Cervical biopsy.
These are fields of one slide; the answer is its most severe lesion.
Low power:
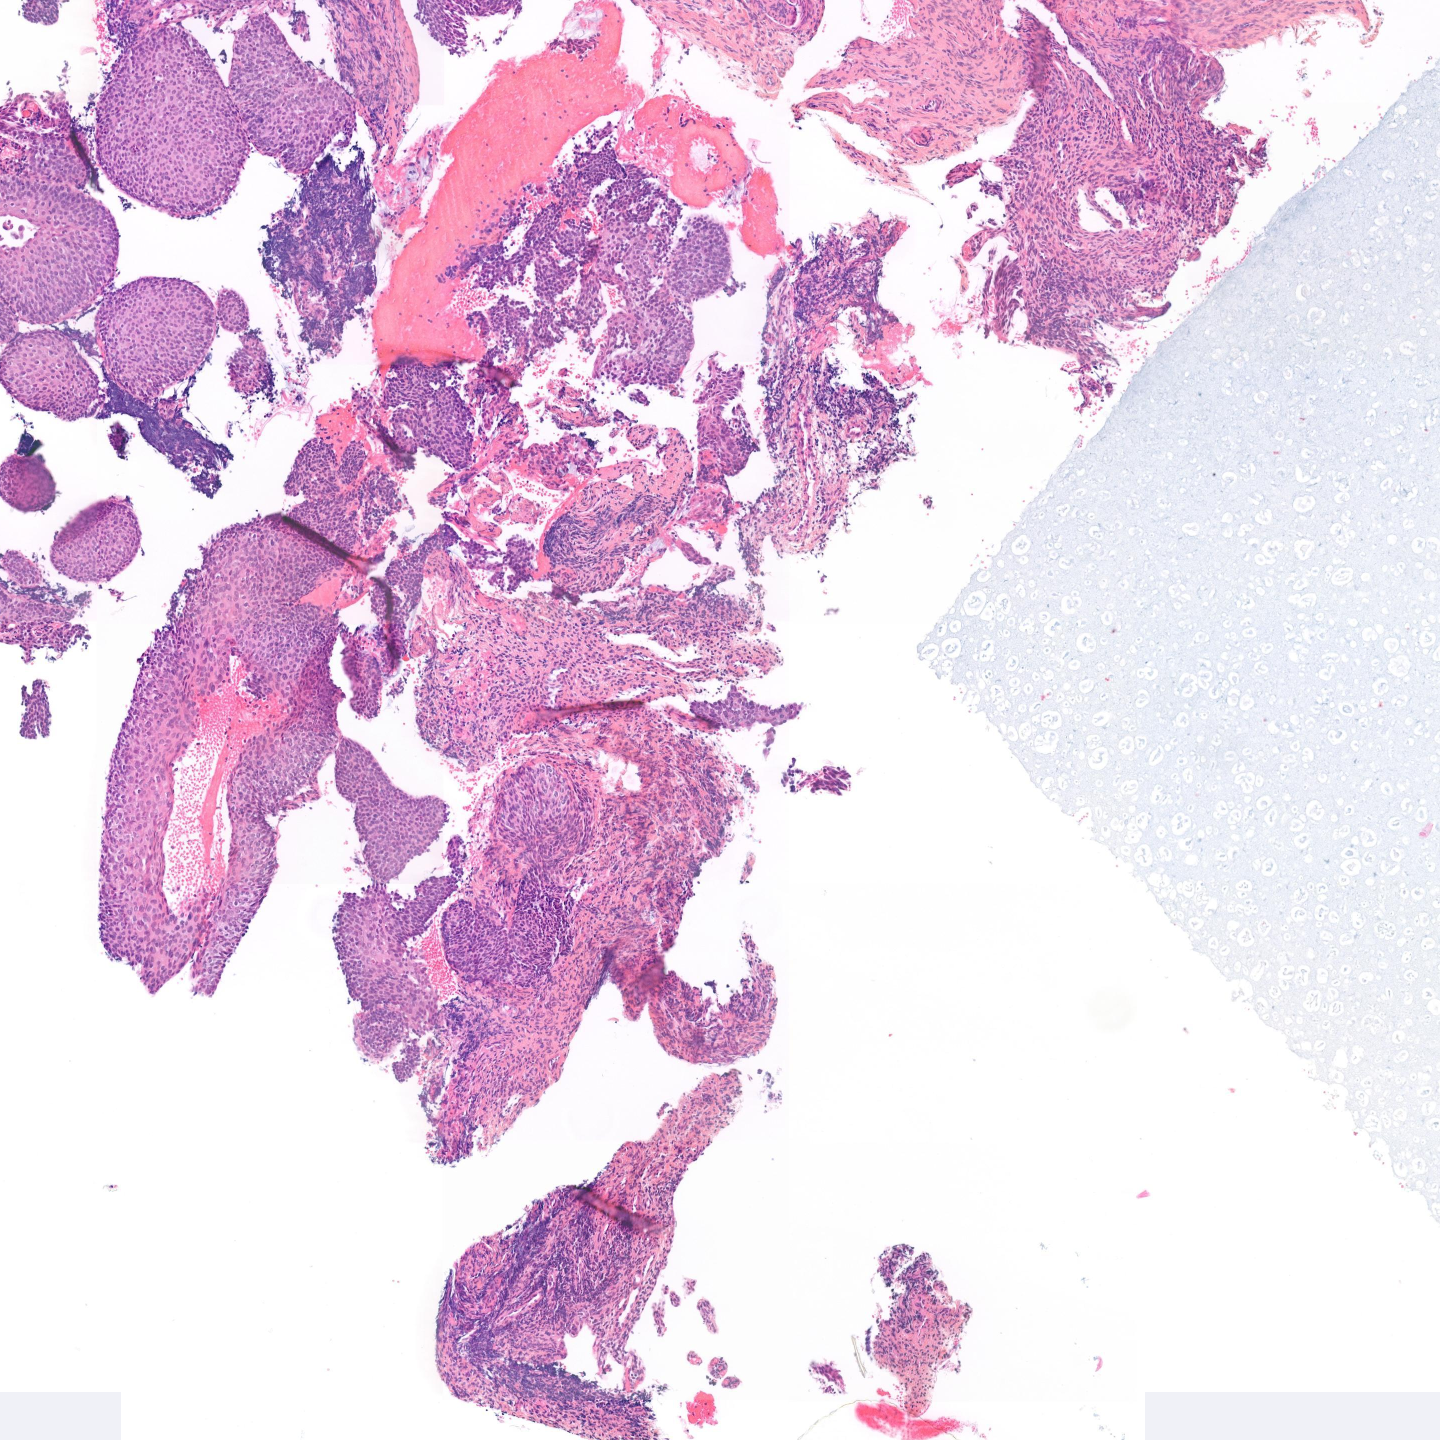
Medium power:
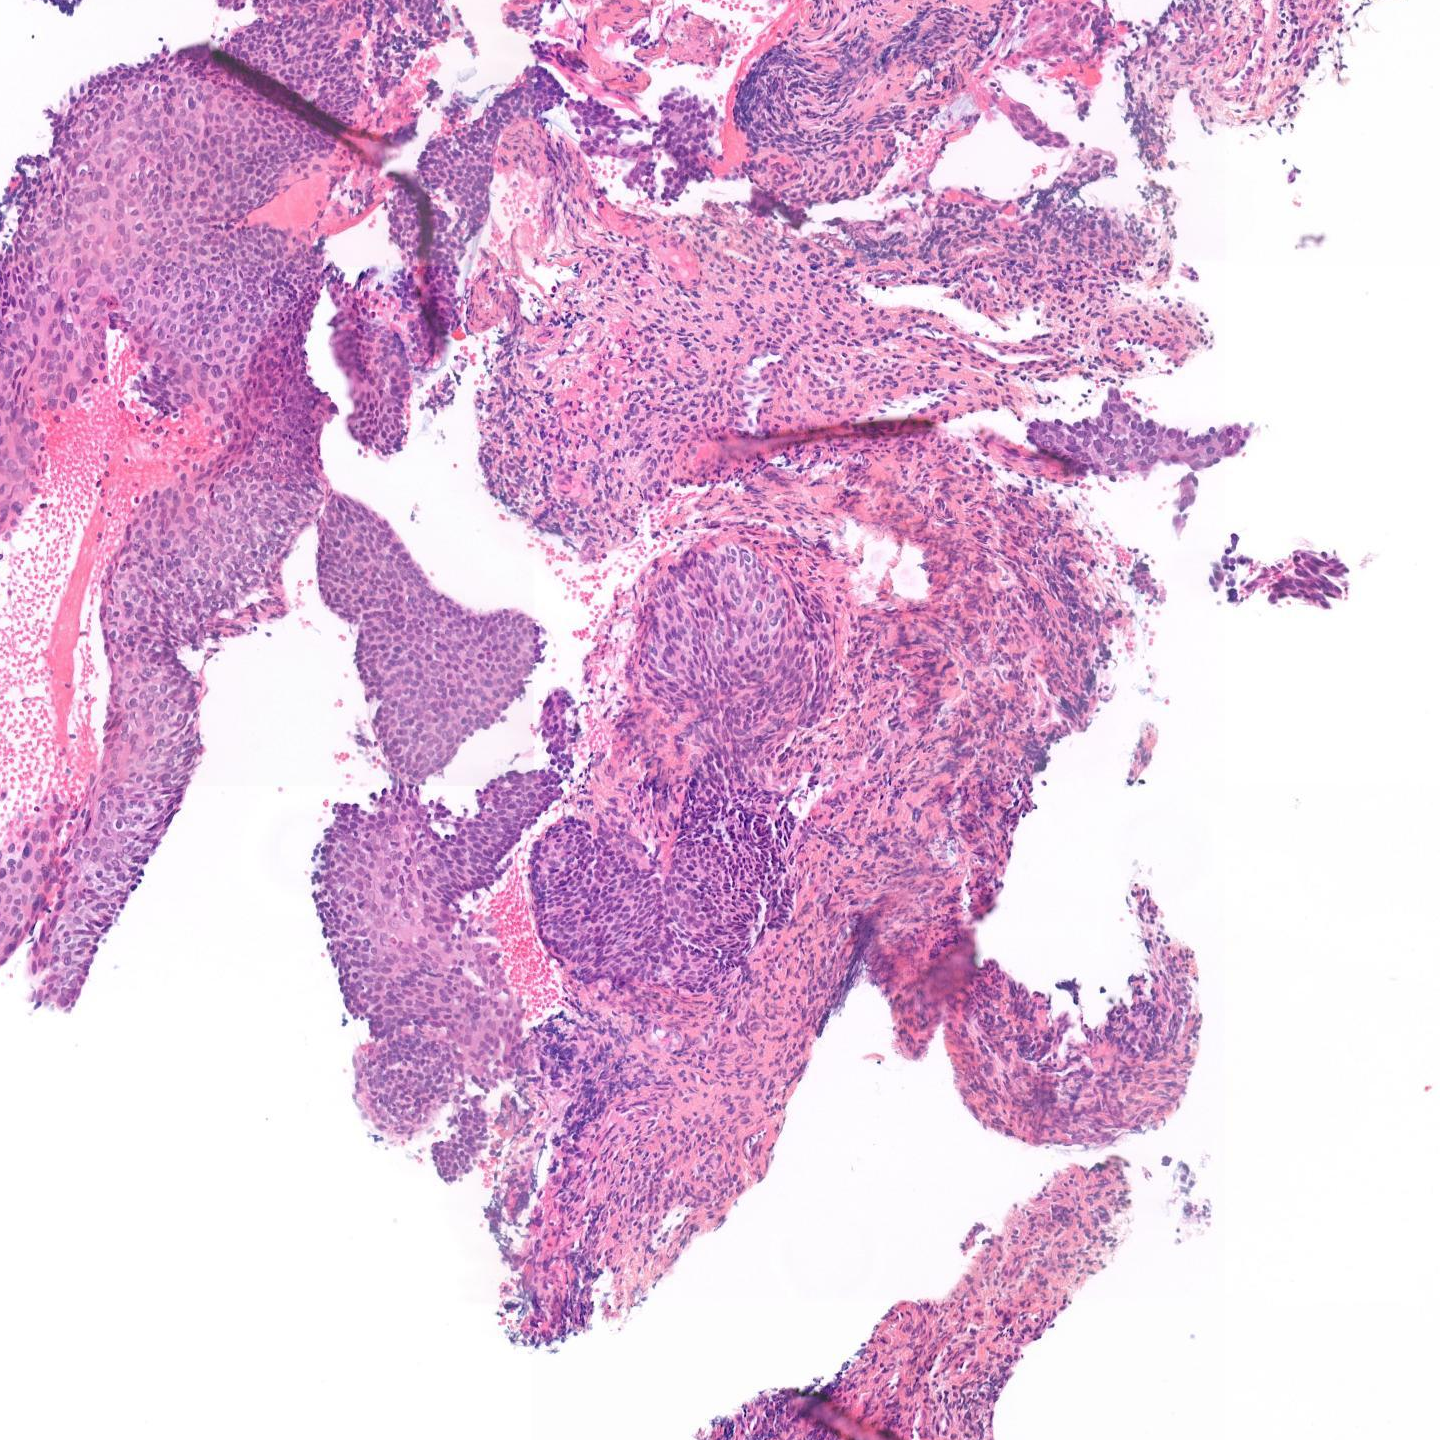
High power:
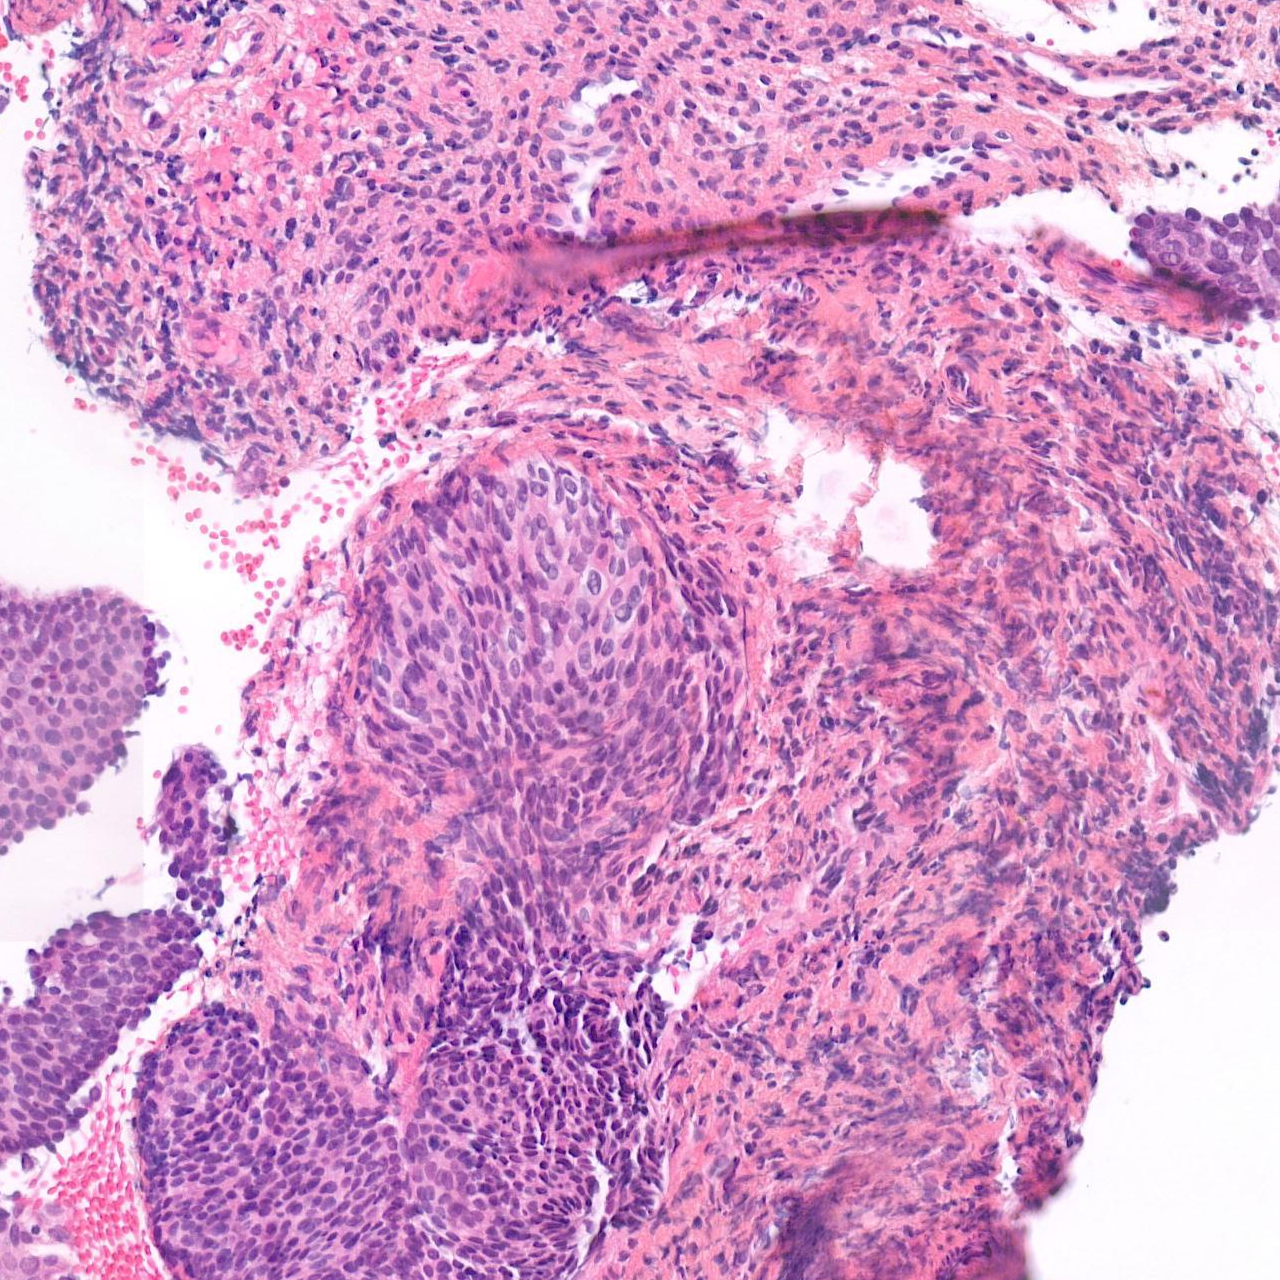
Invasive squamous carcinoma.